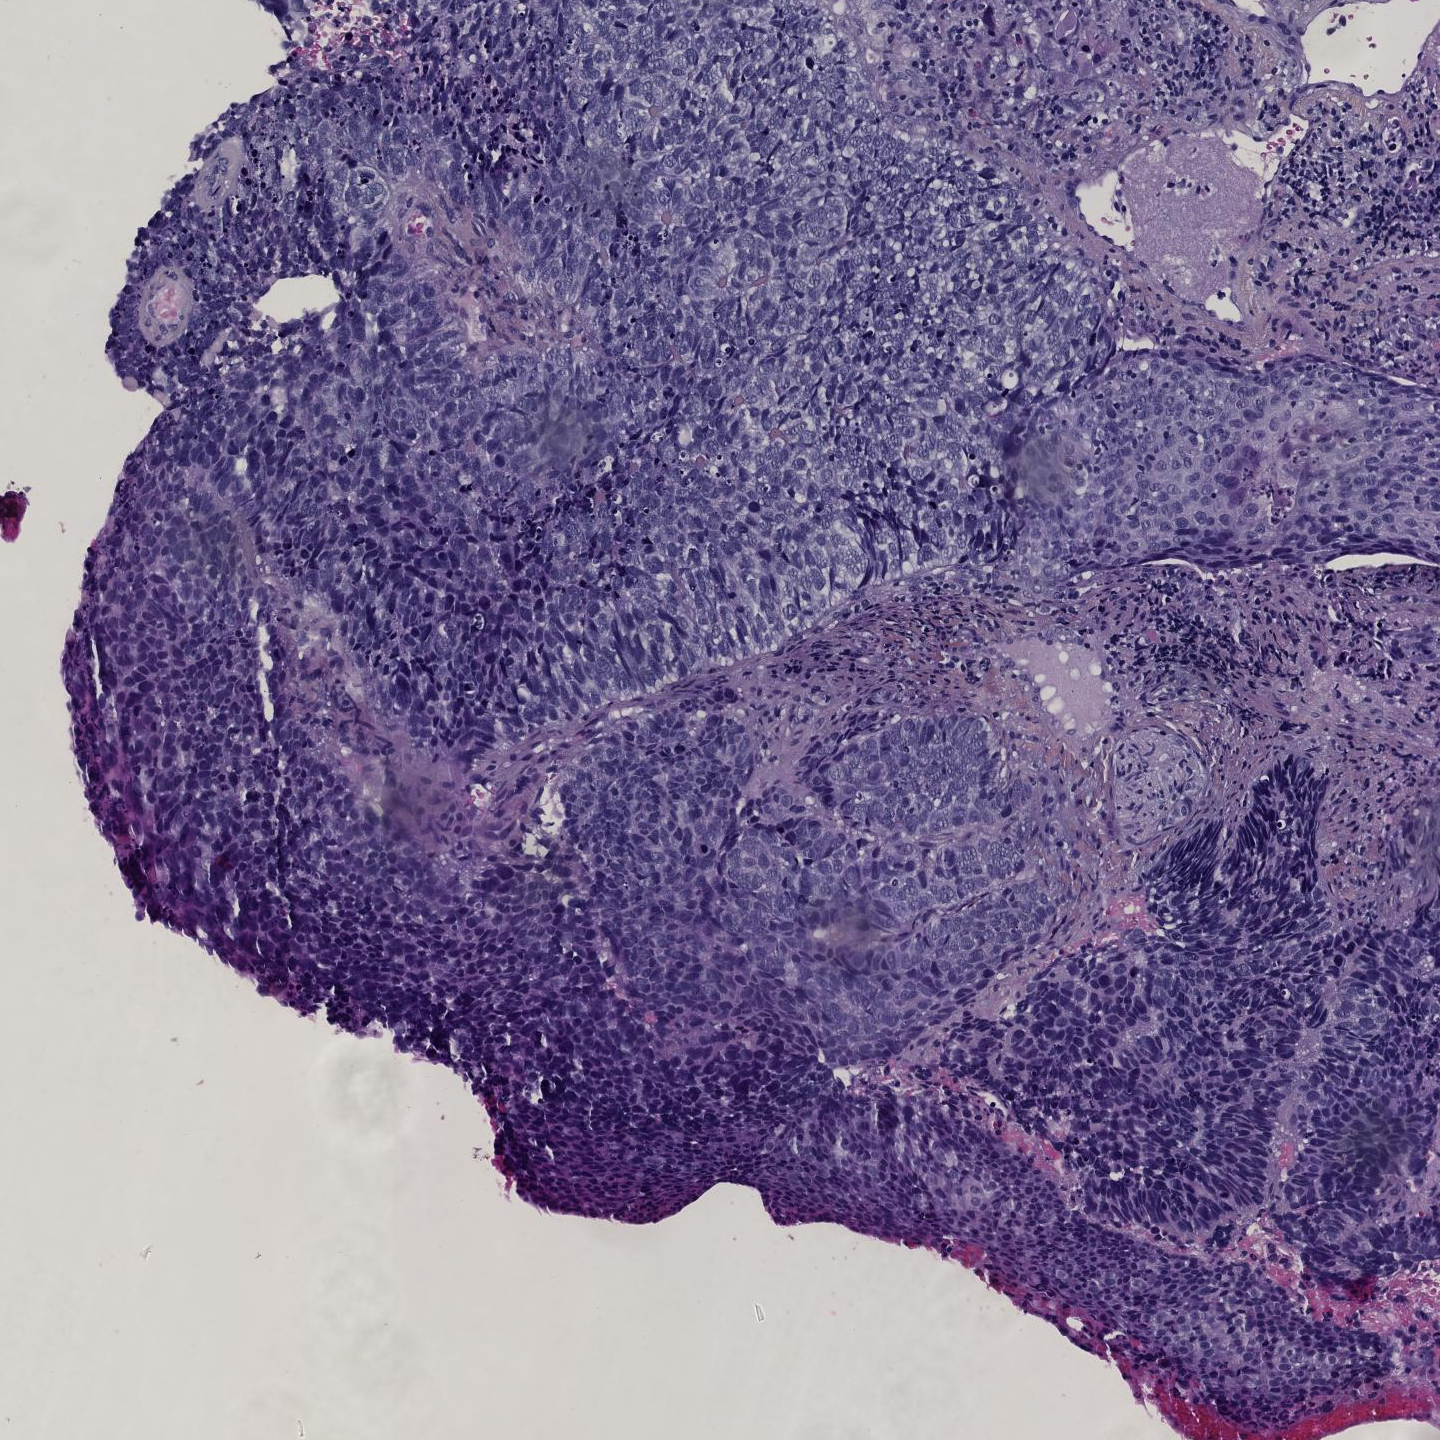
Cervical biopsy.
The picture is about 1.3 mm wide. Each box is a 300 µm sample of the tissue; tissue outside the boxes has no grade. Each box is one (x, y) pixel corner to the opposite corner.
Invasive cancer (squamous carcinoma): (785, 582) to (1116, 913)